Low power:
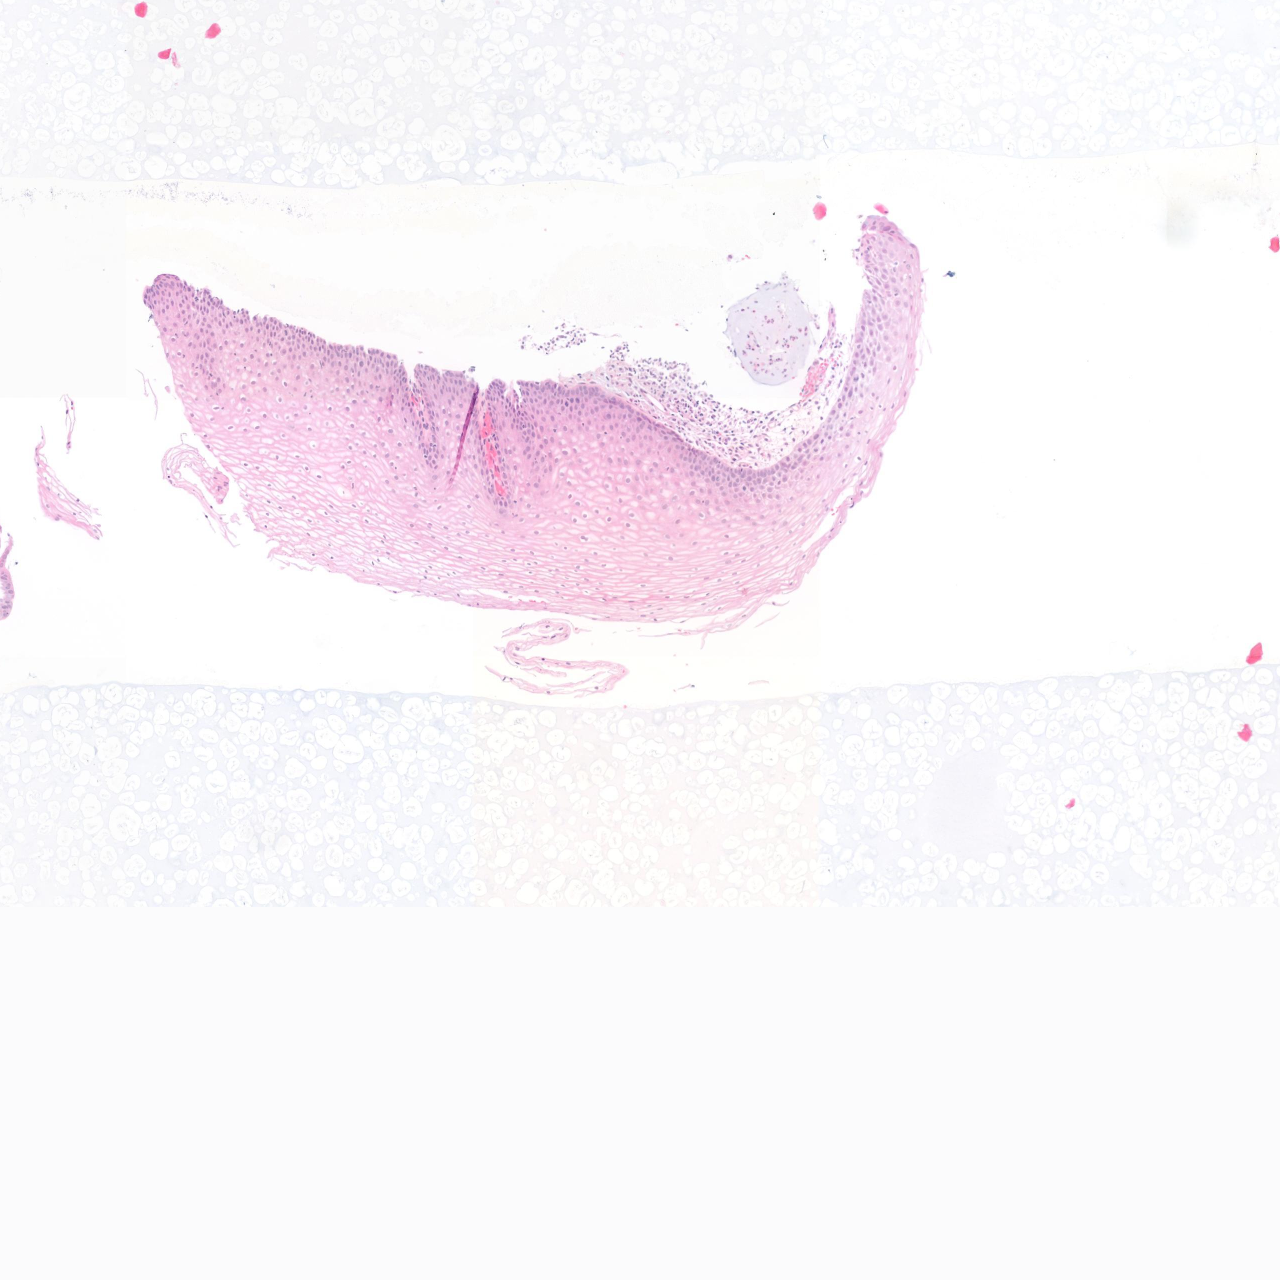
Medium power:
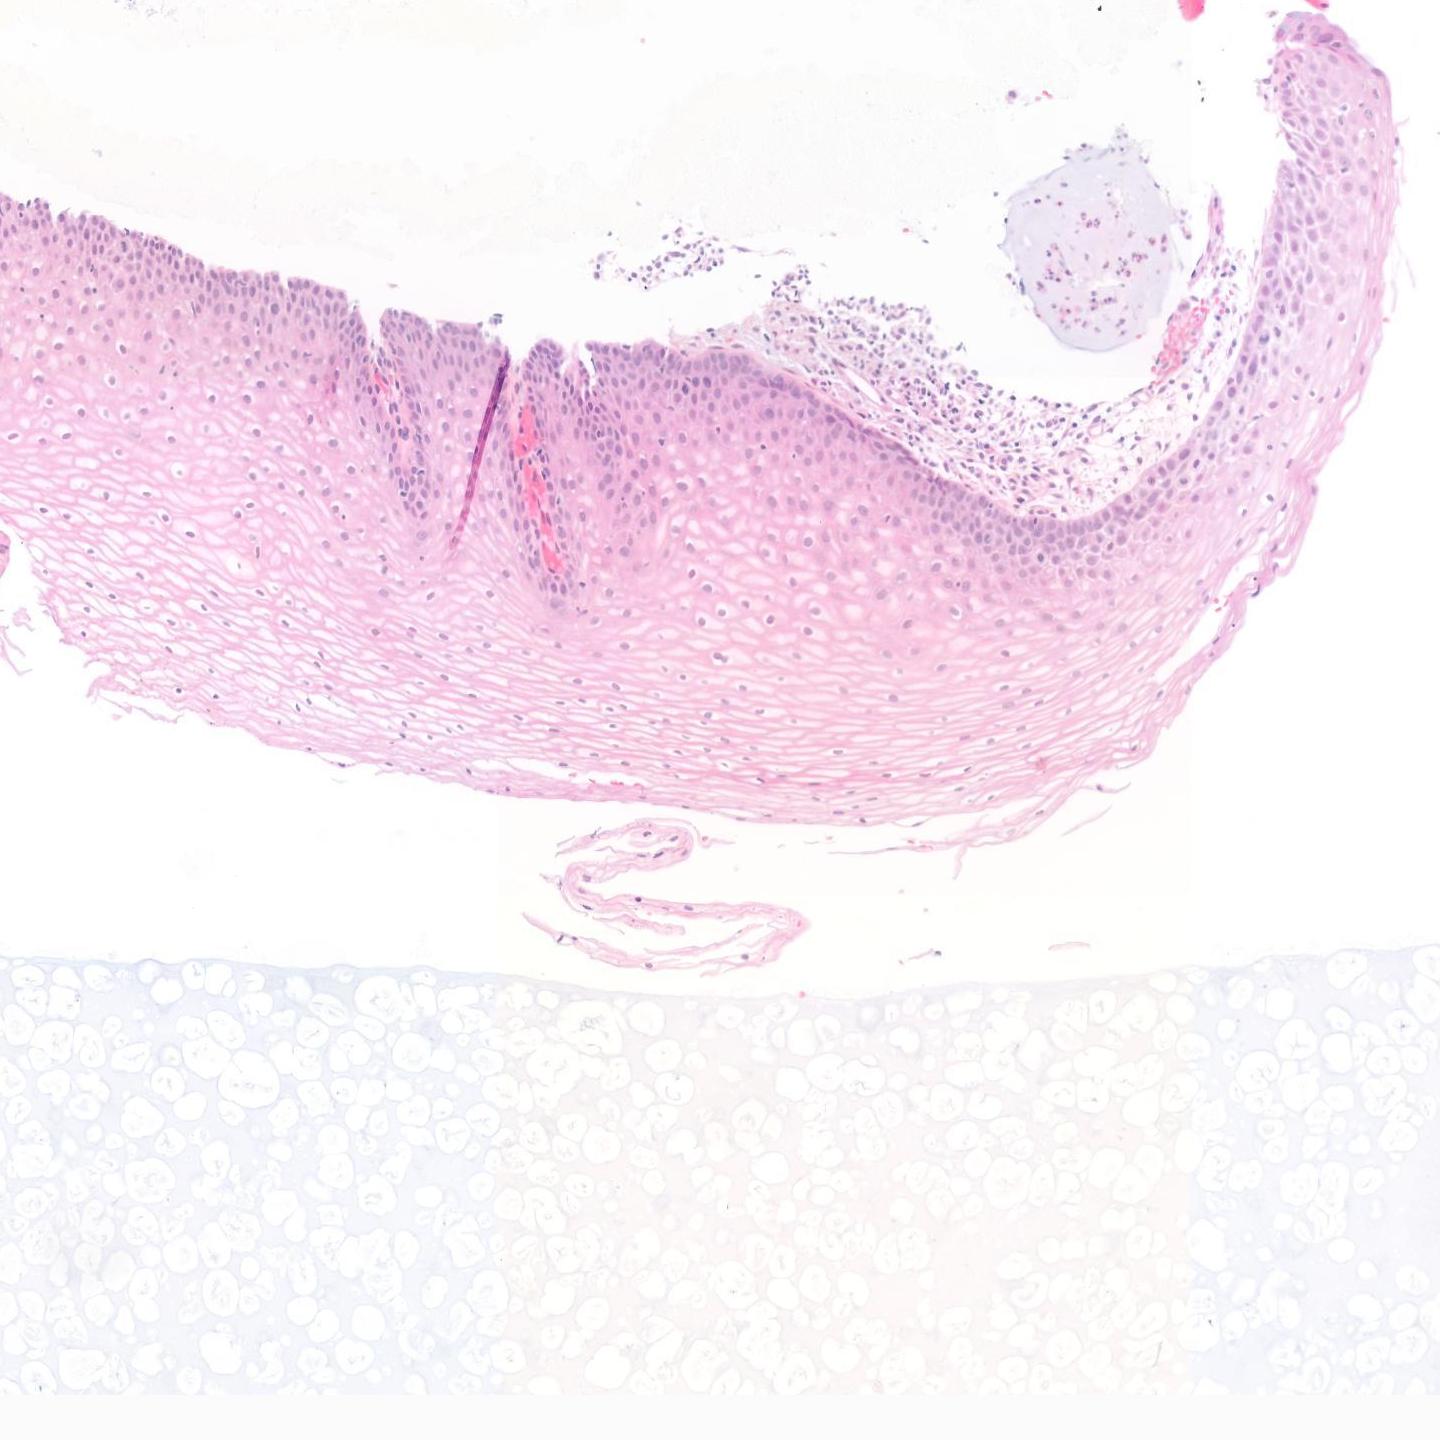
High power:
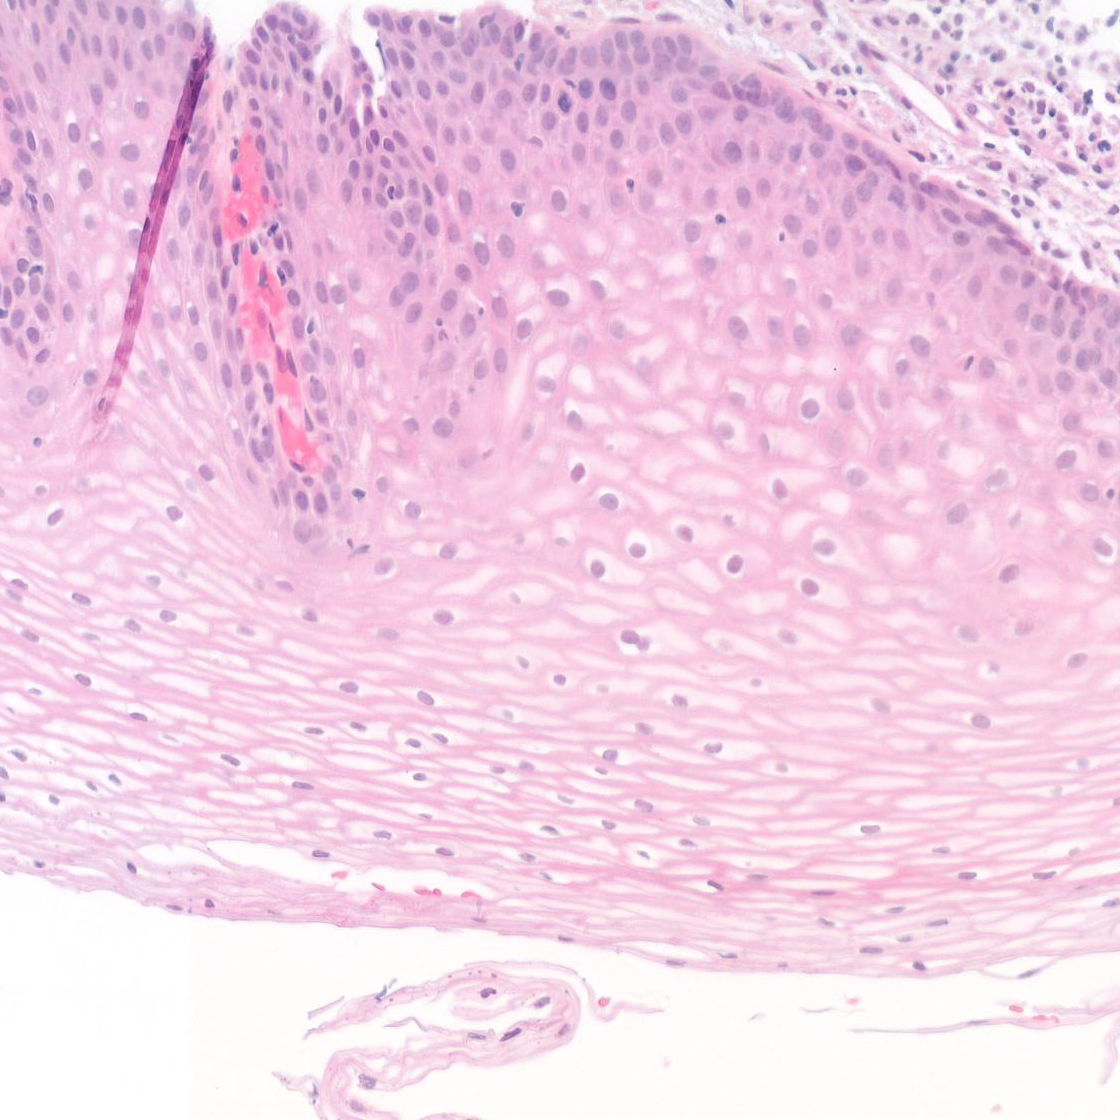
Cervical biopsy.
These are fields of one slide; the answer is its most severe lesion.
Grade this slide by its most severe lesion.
Low-grade squamous intraepithelial lesion.